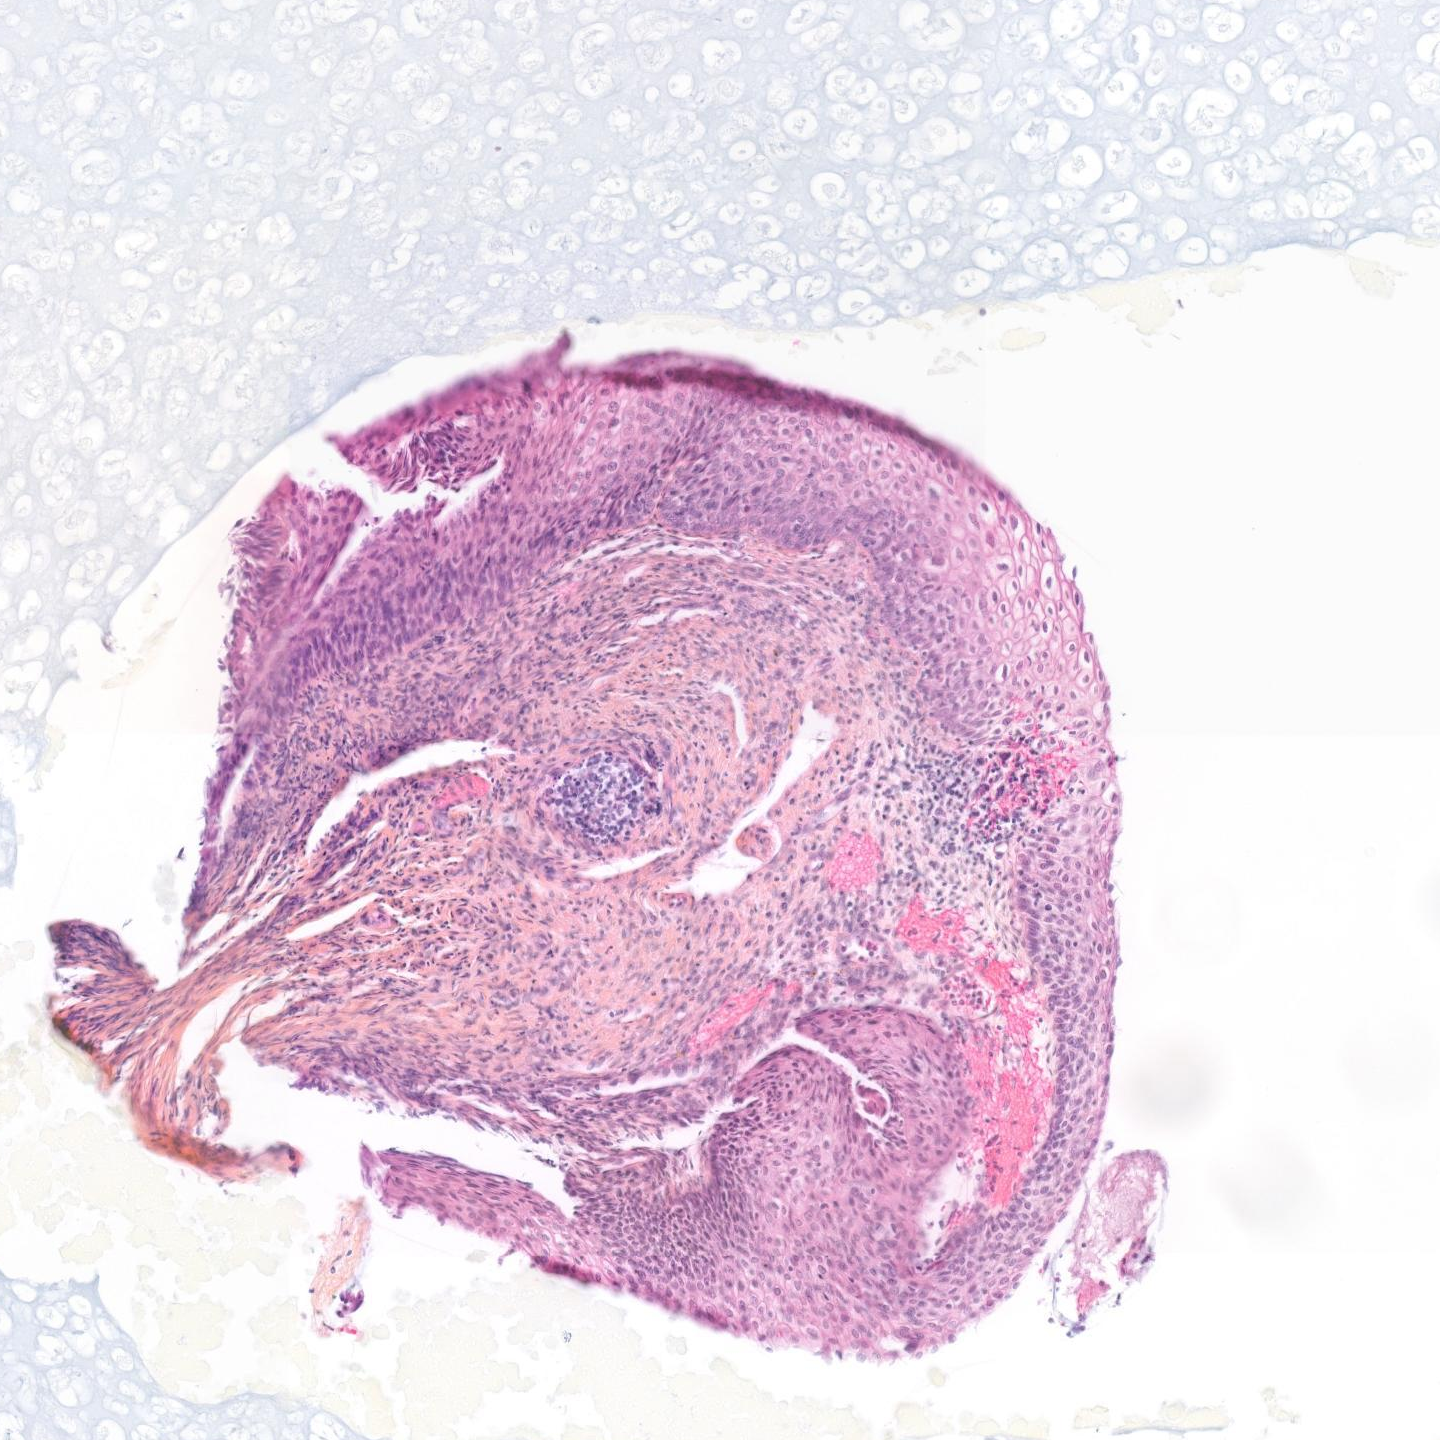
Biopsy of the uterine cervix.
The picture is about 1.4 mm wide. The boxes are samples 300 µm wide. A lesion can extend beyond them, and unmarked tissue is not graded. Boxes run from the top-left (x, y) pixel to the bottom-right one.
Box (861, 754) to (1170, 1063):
Low-grade squamous intraepithelial lesion.